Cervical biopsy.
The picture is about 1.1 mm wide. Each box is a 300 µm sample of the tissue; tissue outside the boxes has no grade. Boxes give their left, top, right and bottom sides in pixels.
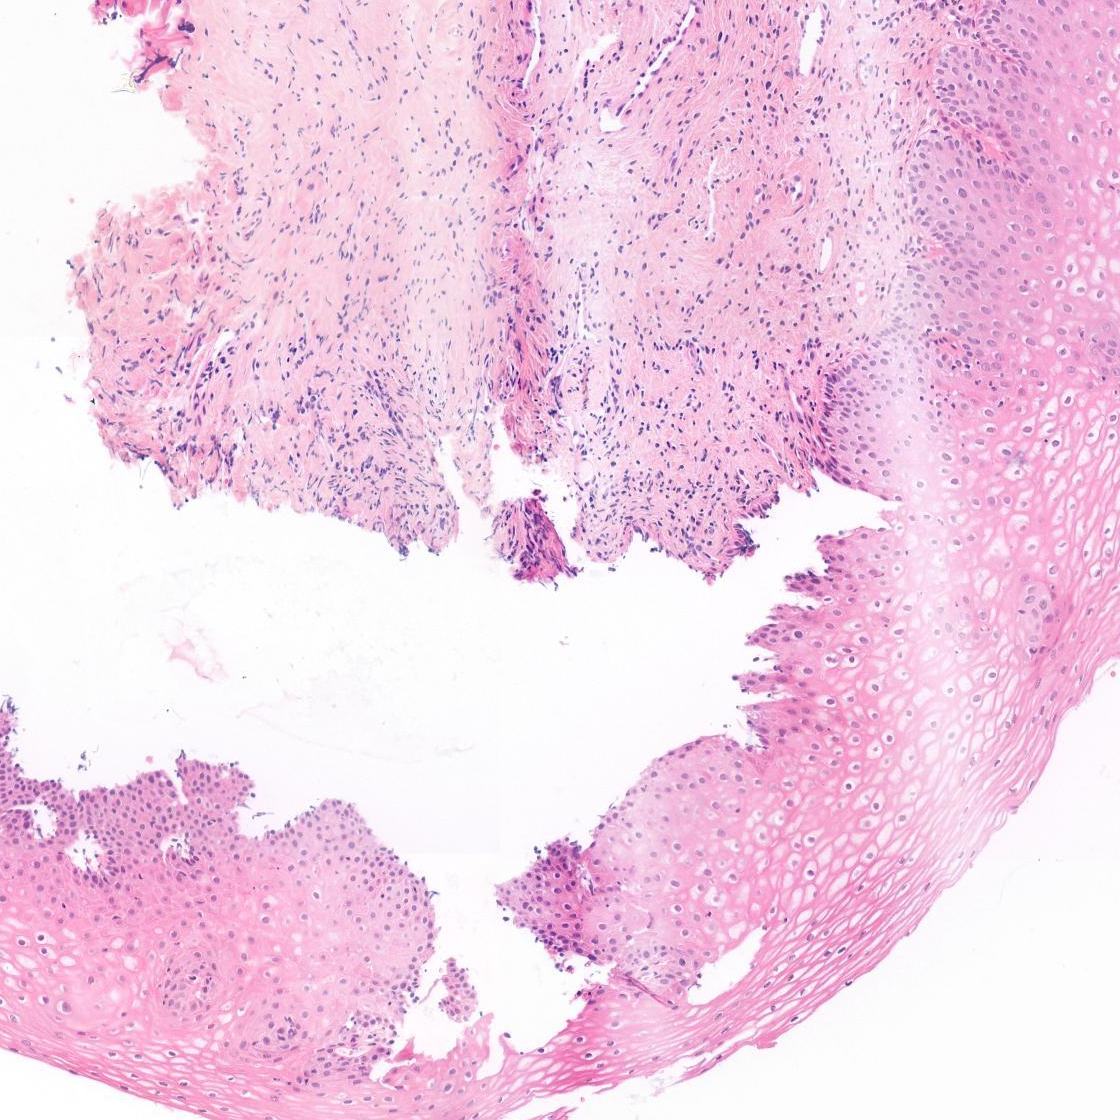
Low-grade squamous intraepithelial lesion: left=762, top=174, right=1071, bottom=484; left=601, top=507, right=911, bottom=816